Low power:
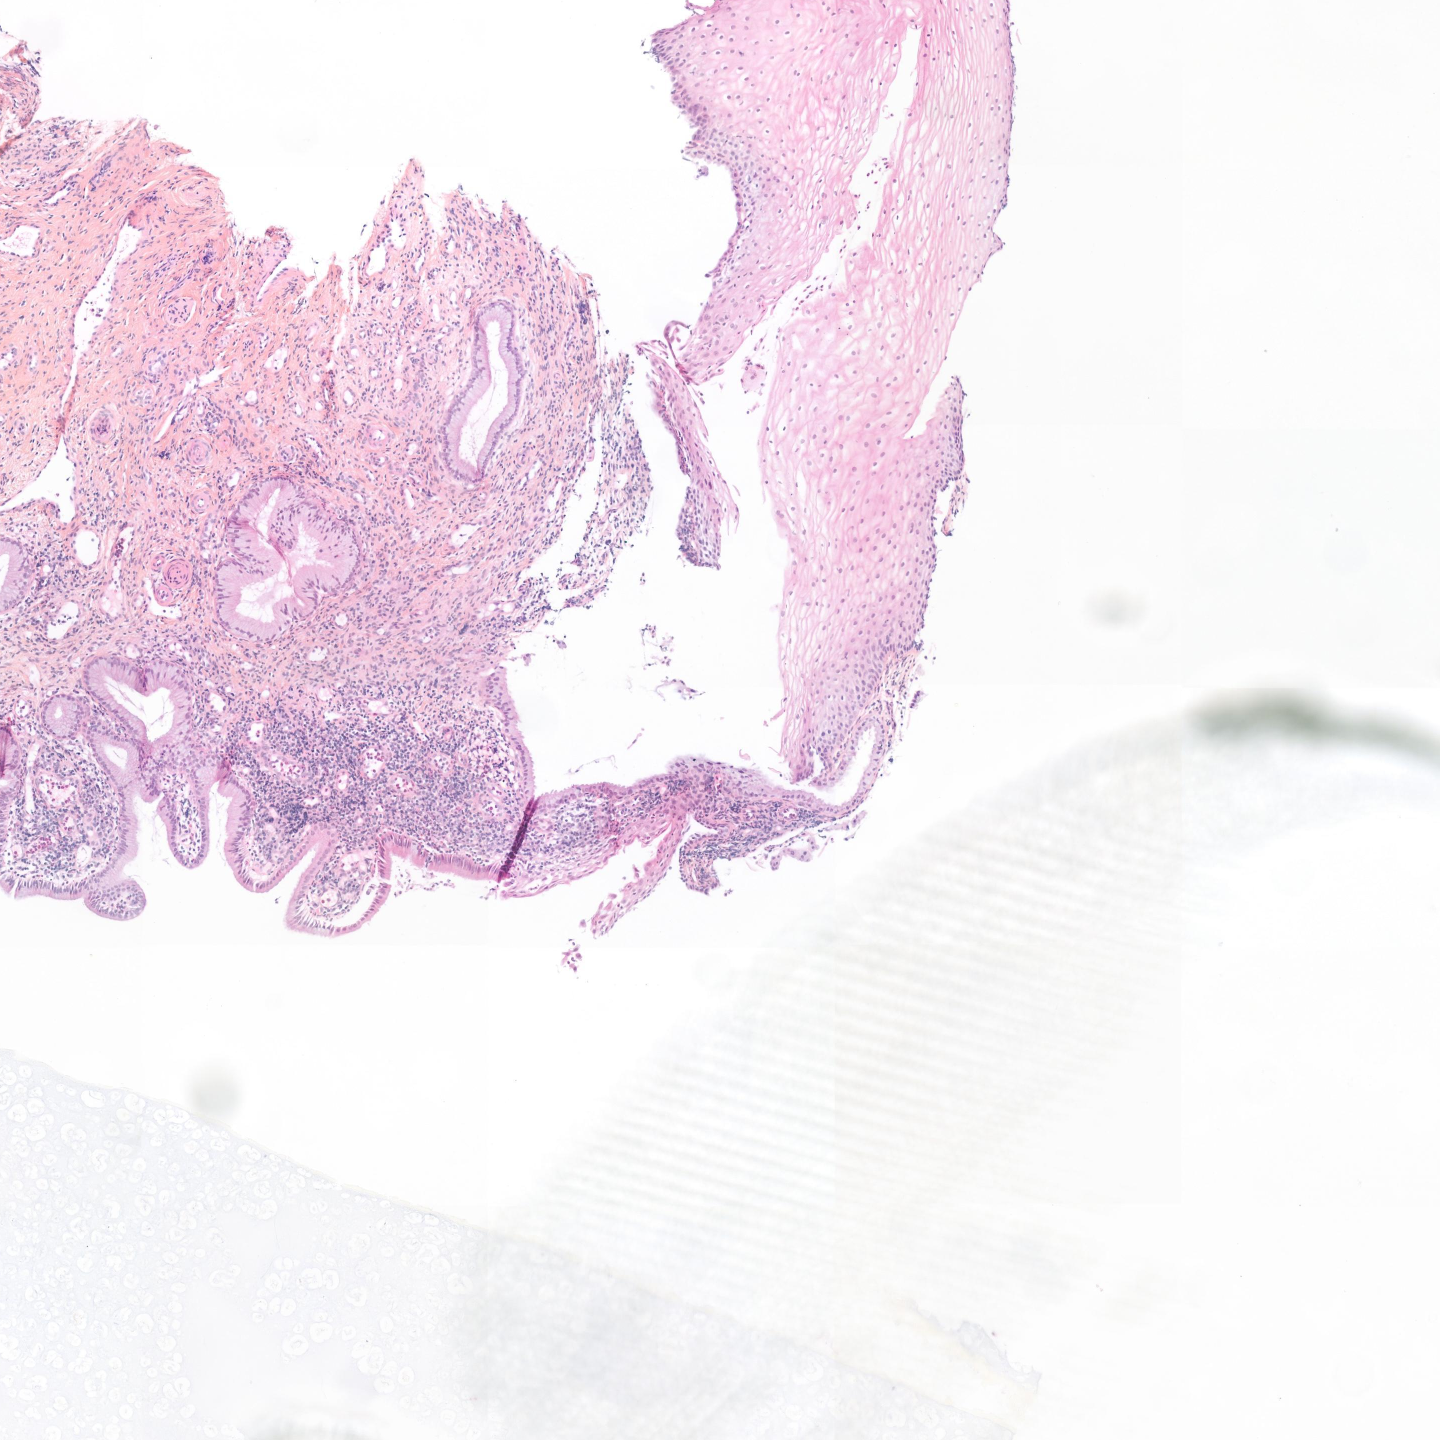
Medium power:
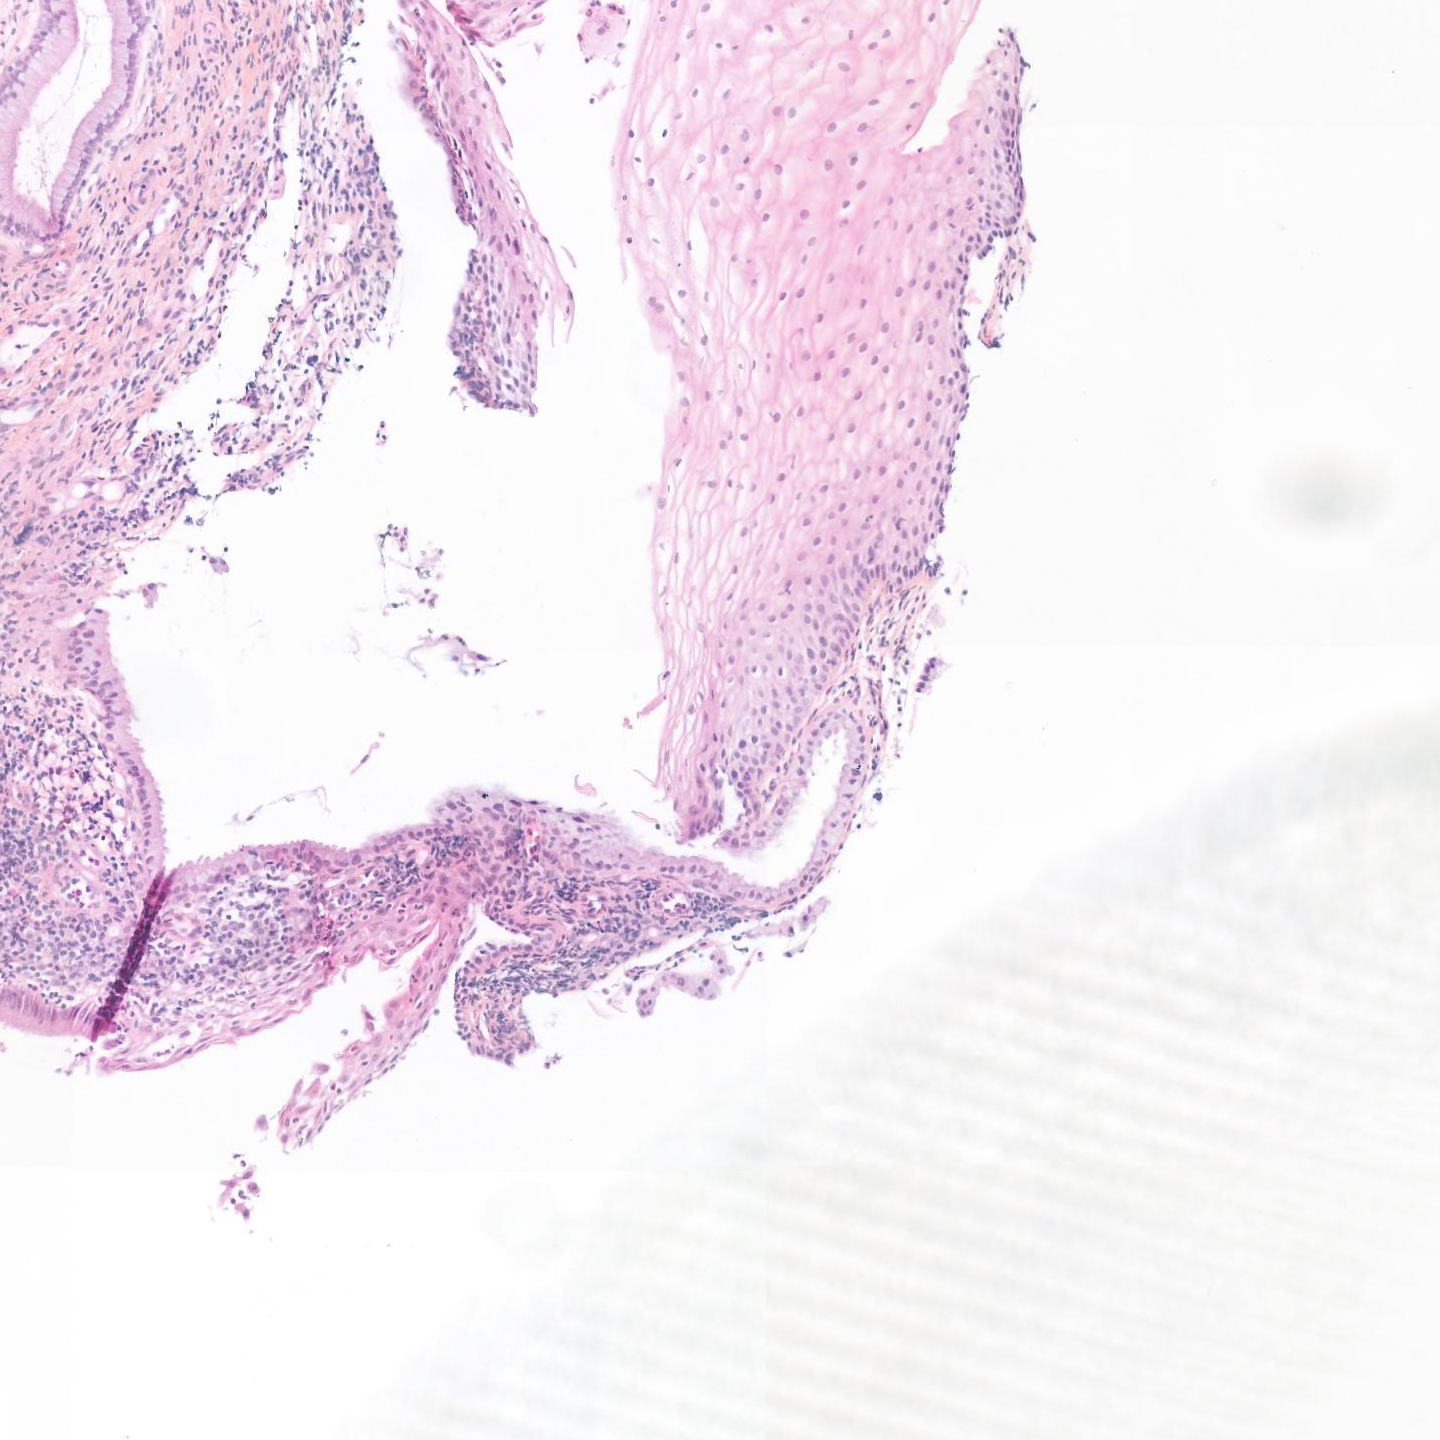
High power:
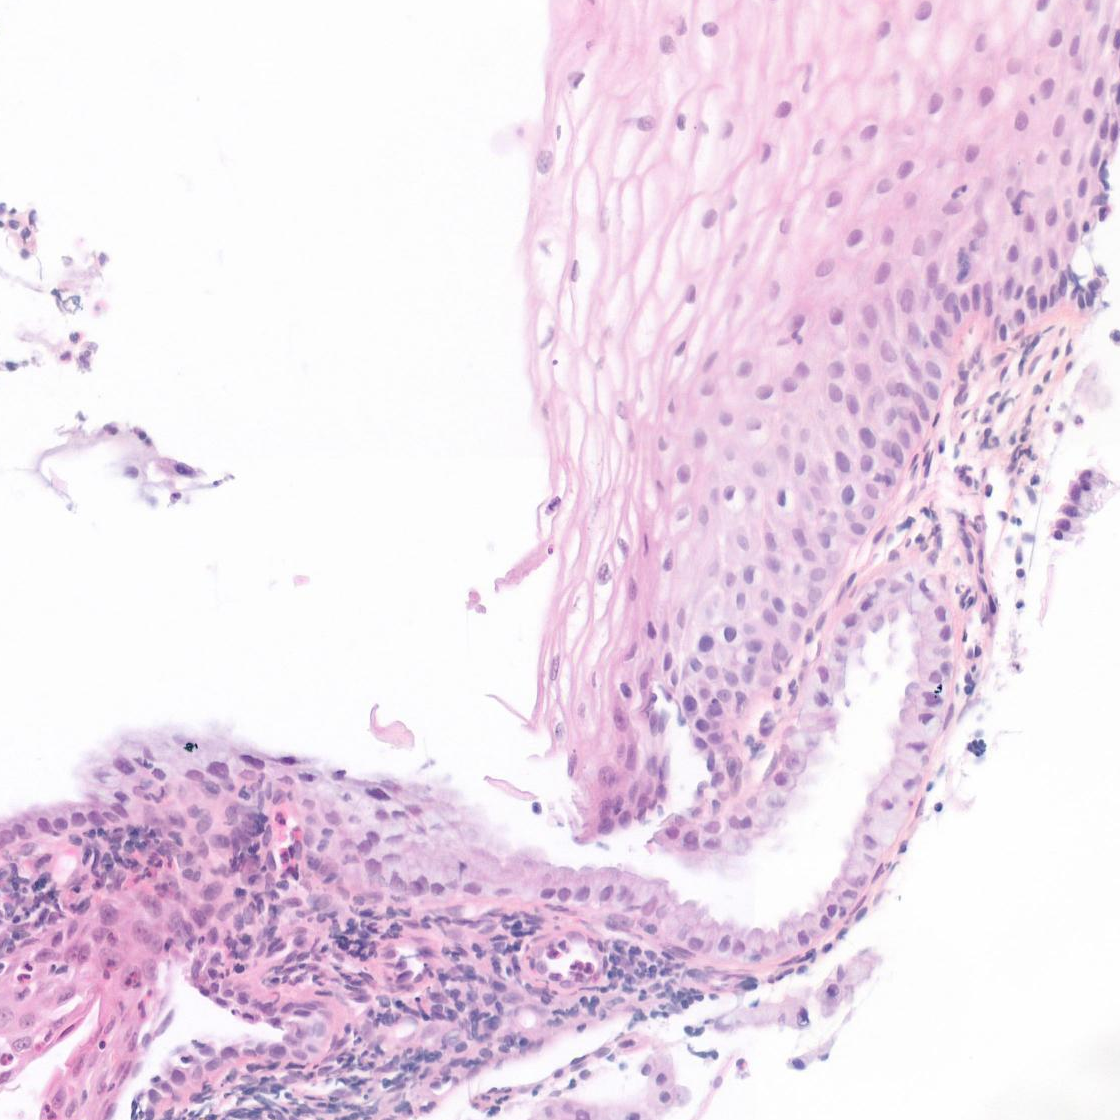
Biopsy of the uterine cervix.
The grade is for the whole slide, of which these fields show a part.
Most severe finding on the slide: benign.